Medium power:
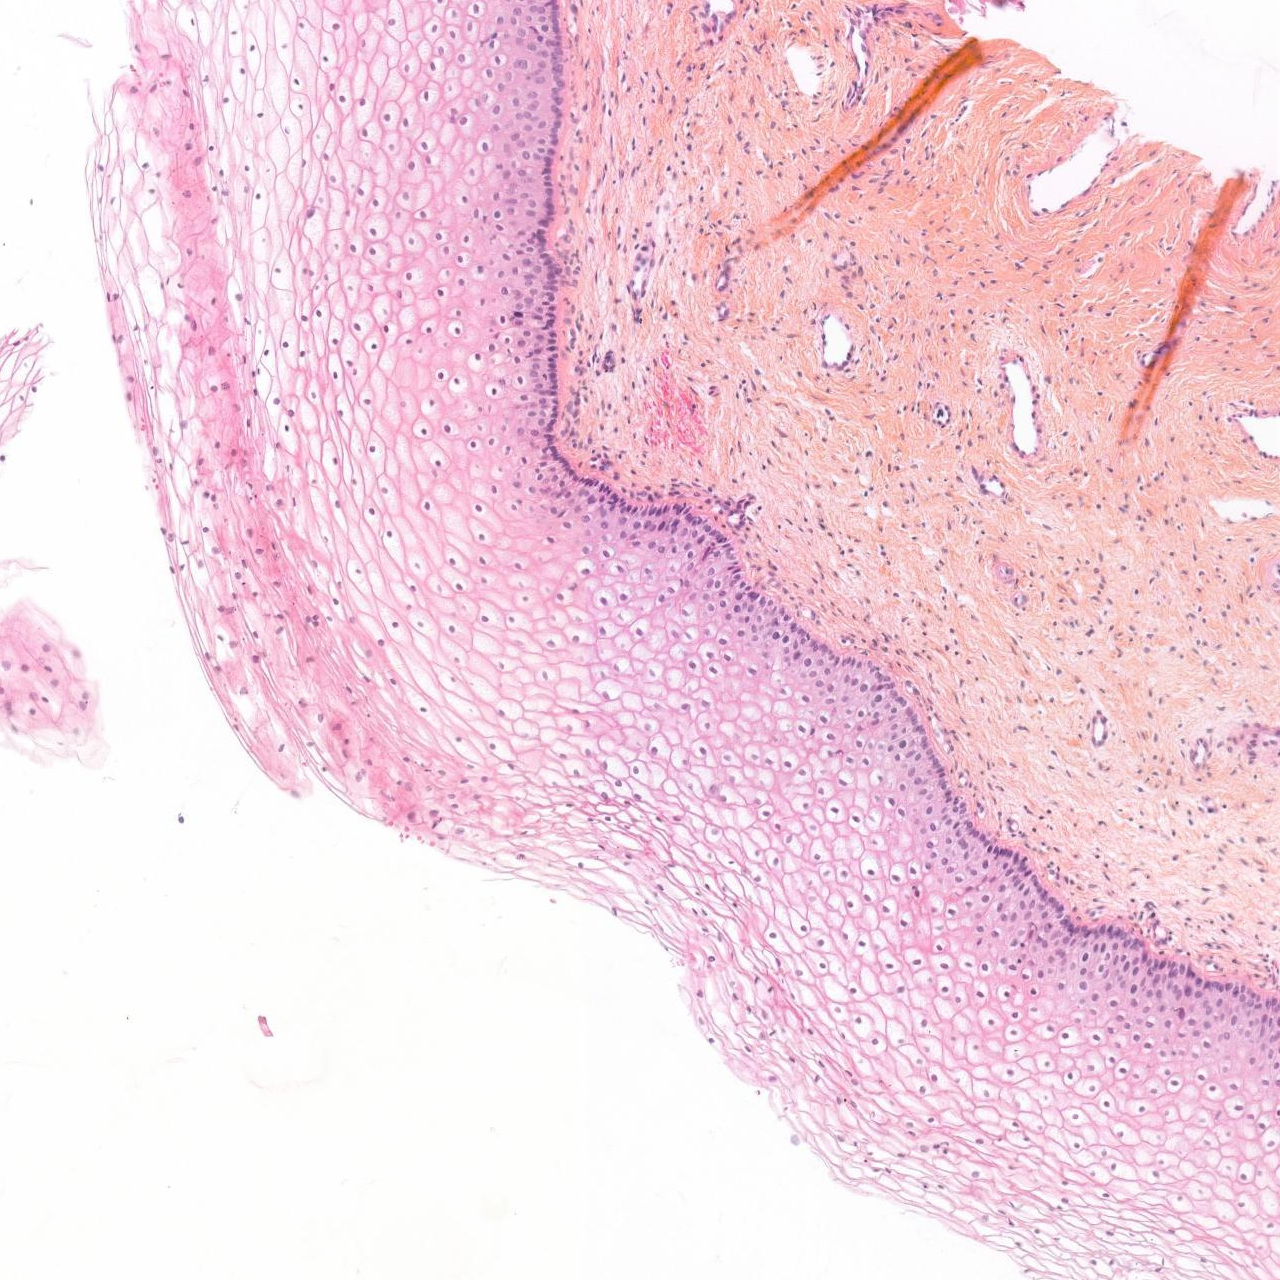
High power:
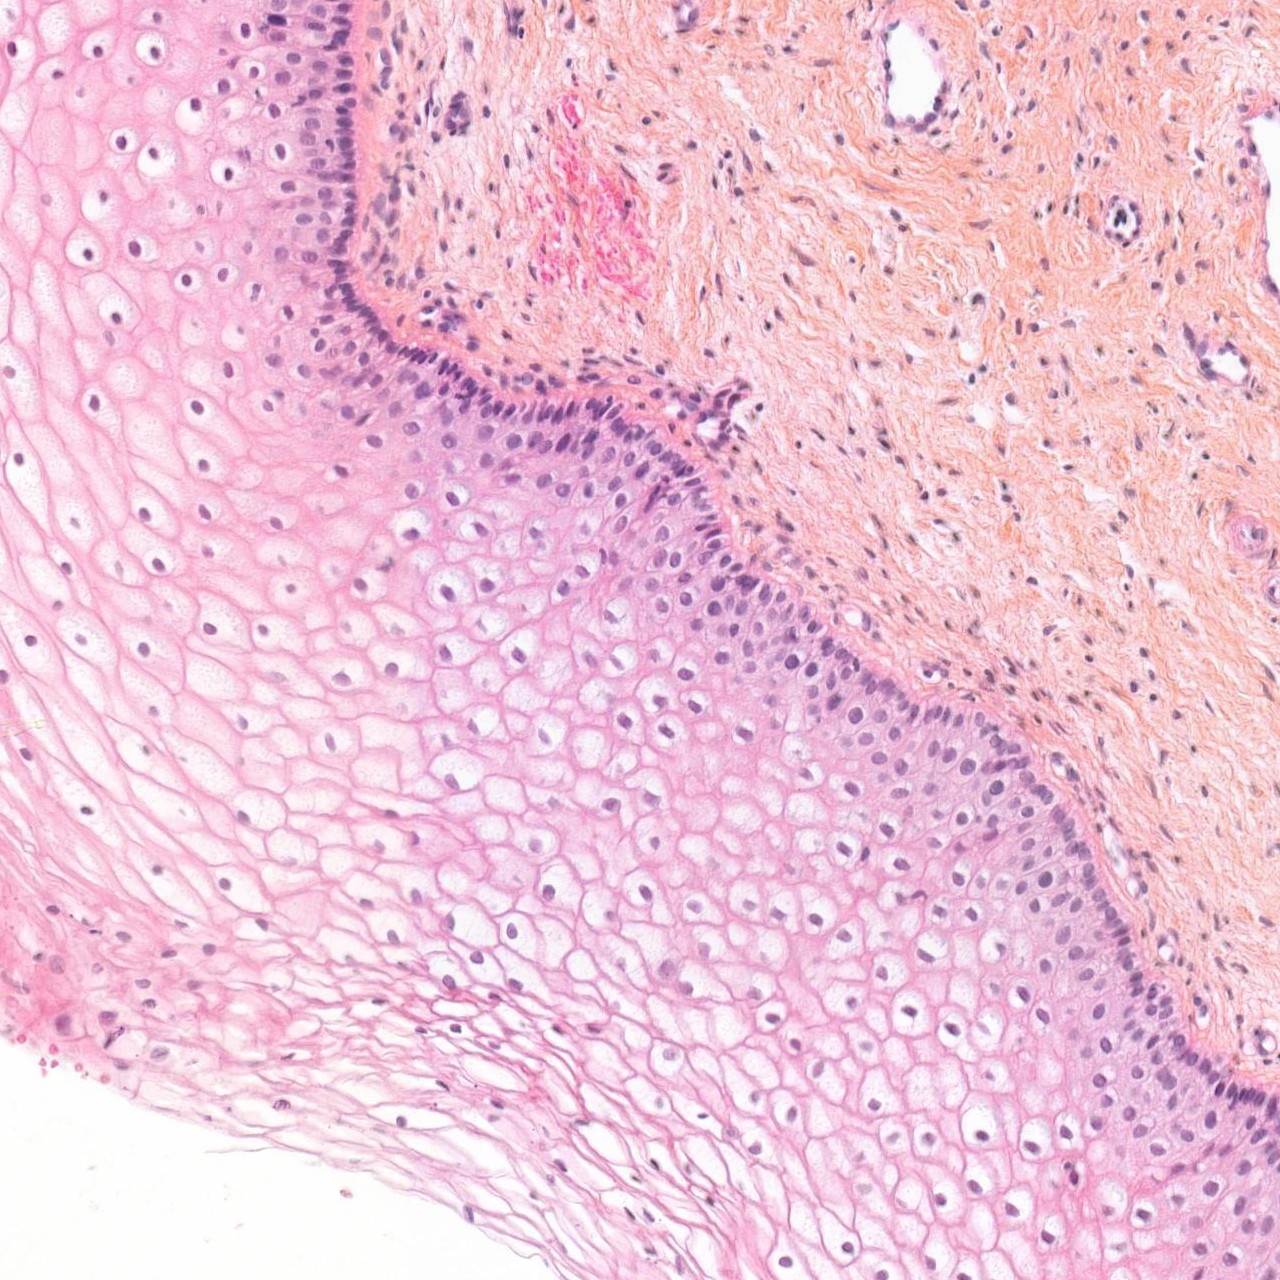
Cervical biopsy.
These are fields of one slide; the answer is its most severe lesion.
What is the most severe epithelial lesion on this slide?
Most severe finding on the slide: benign.